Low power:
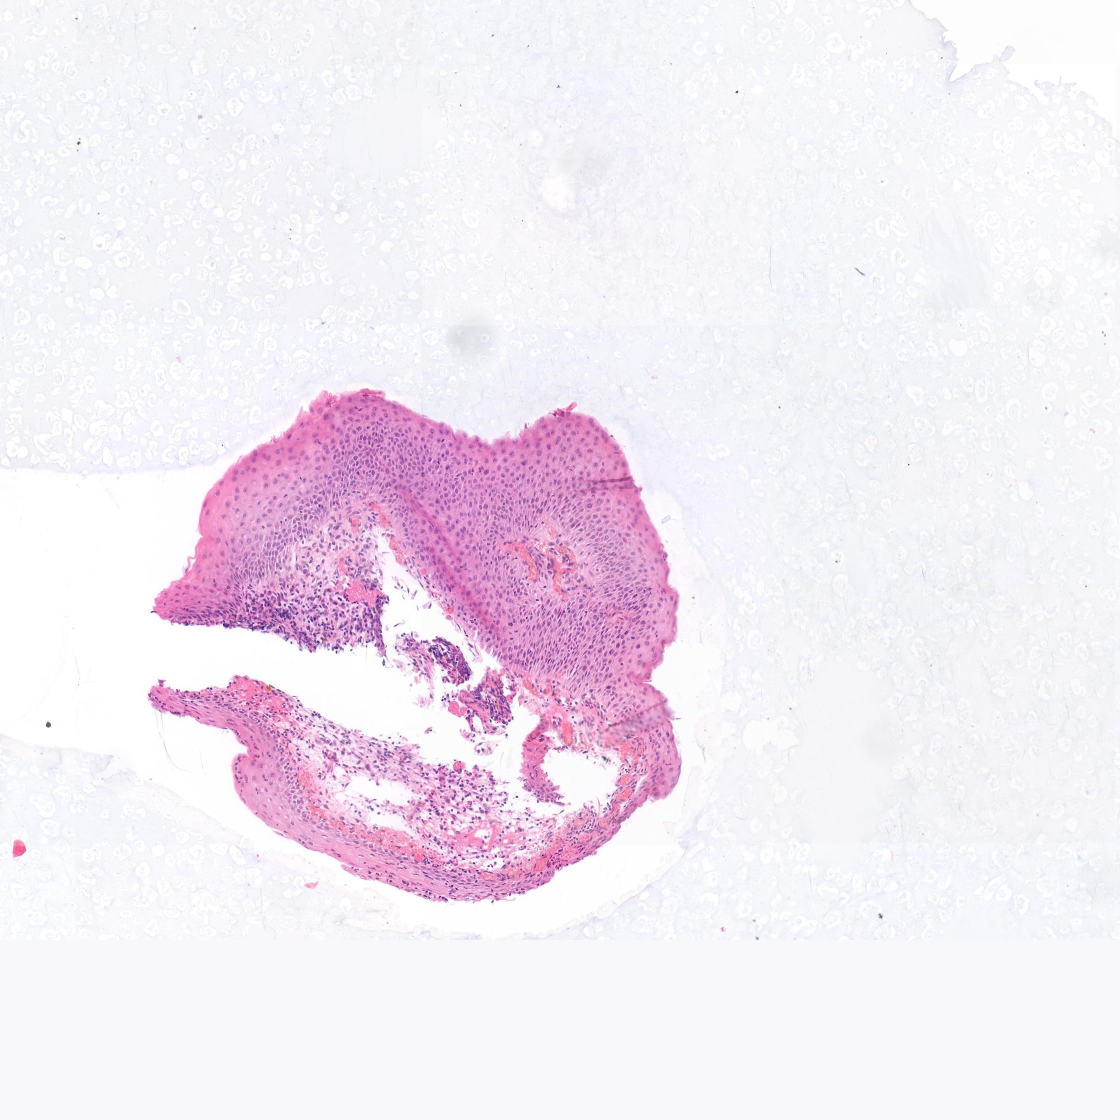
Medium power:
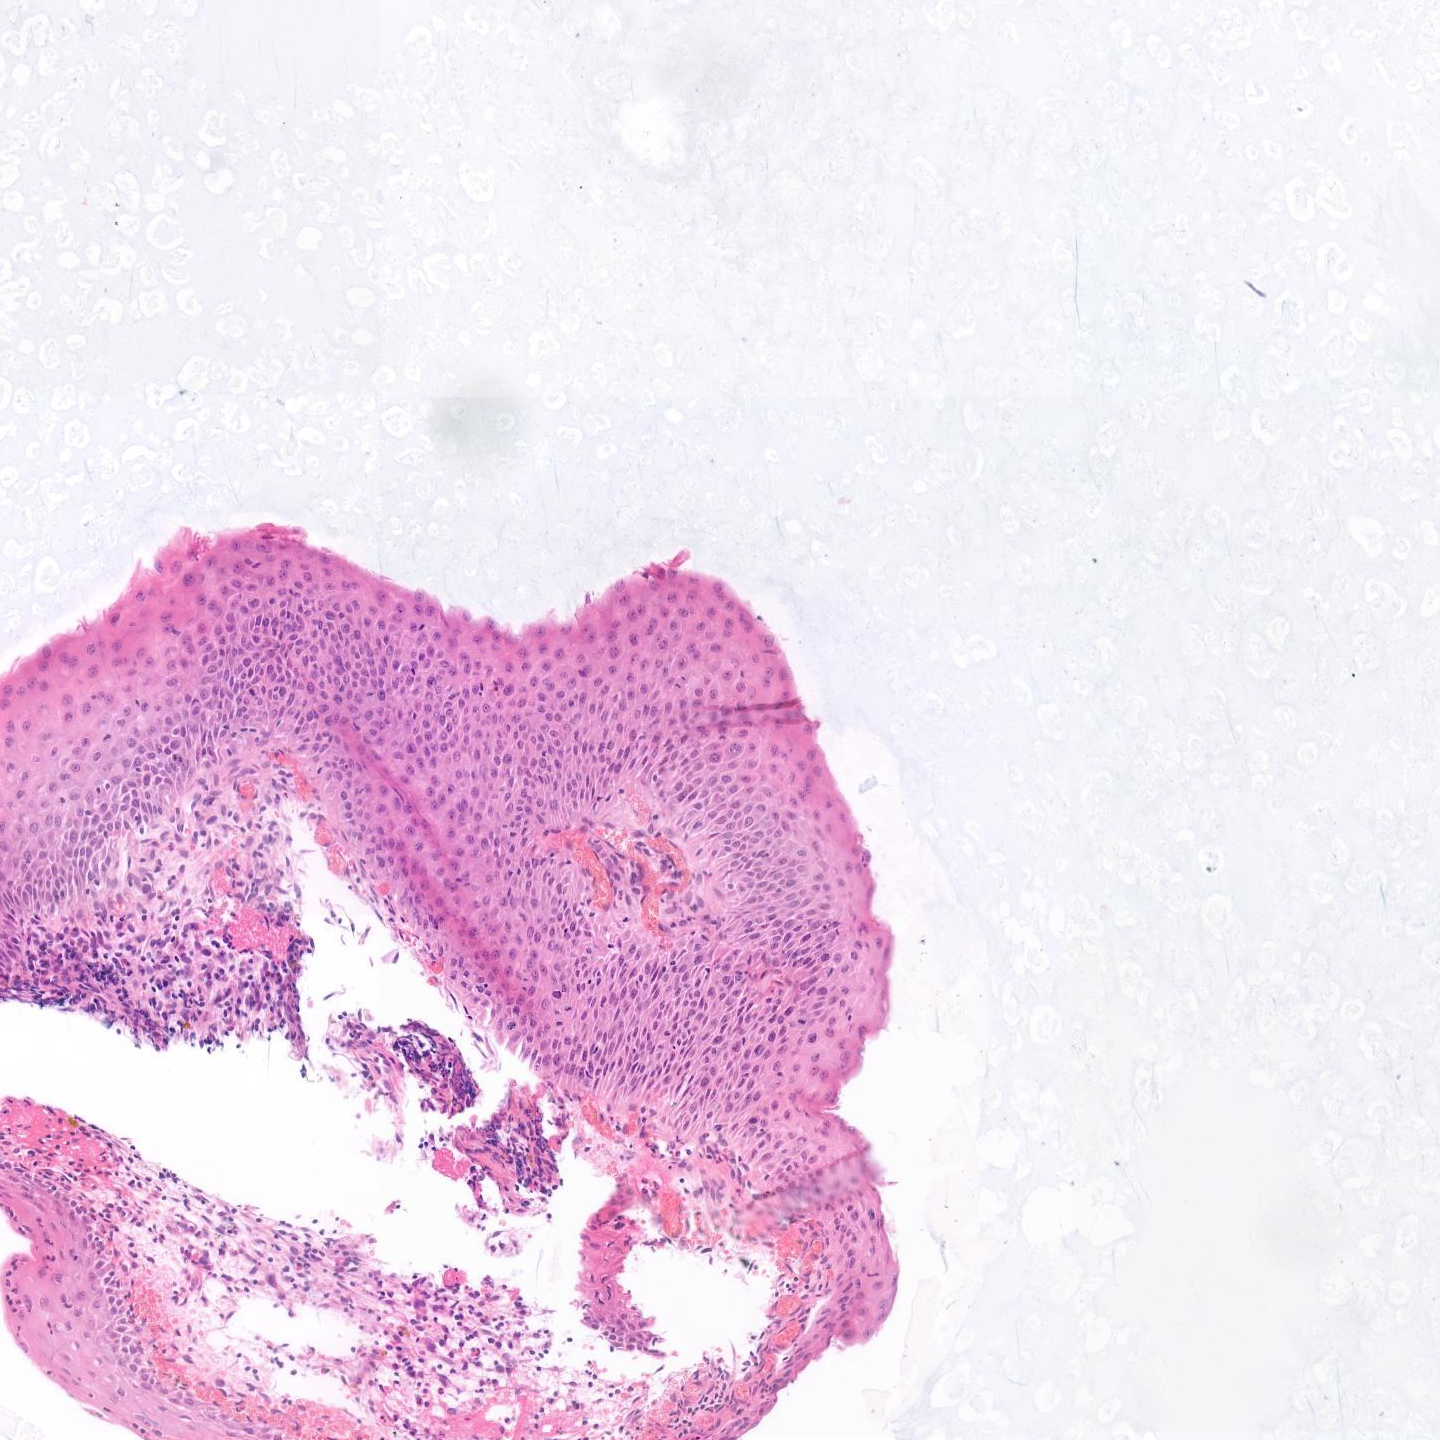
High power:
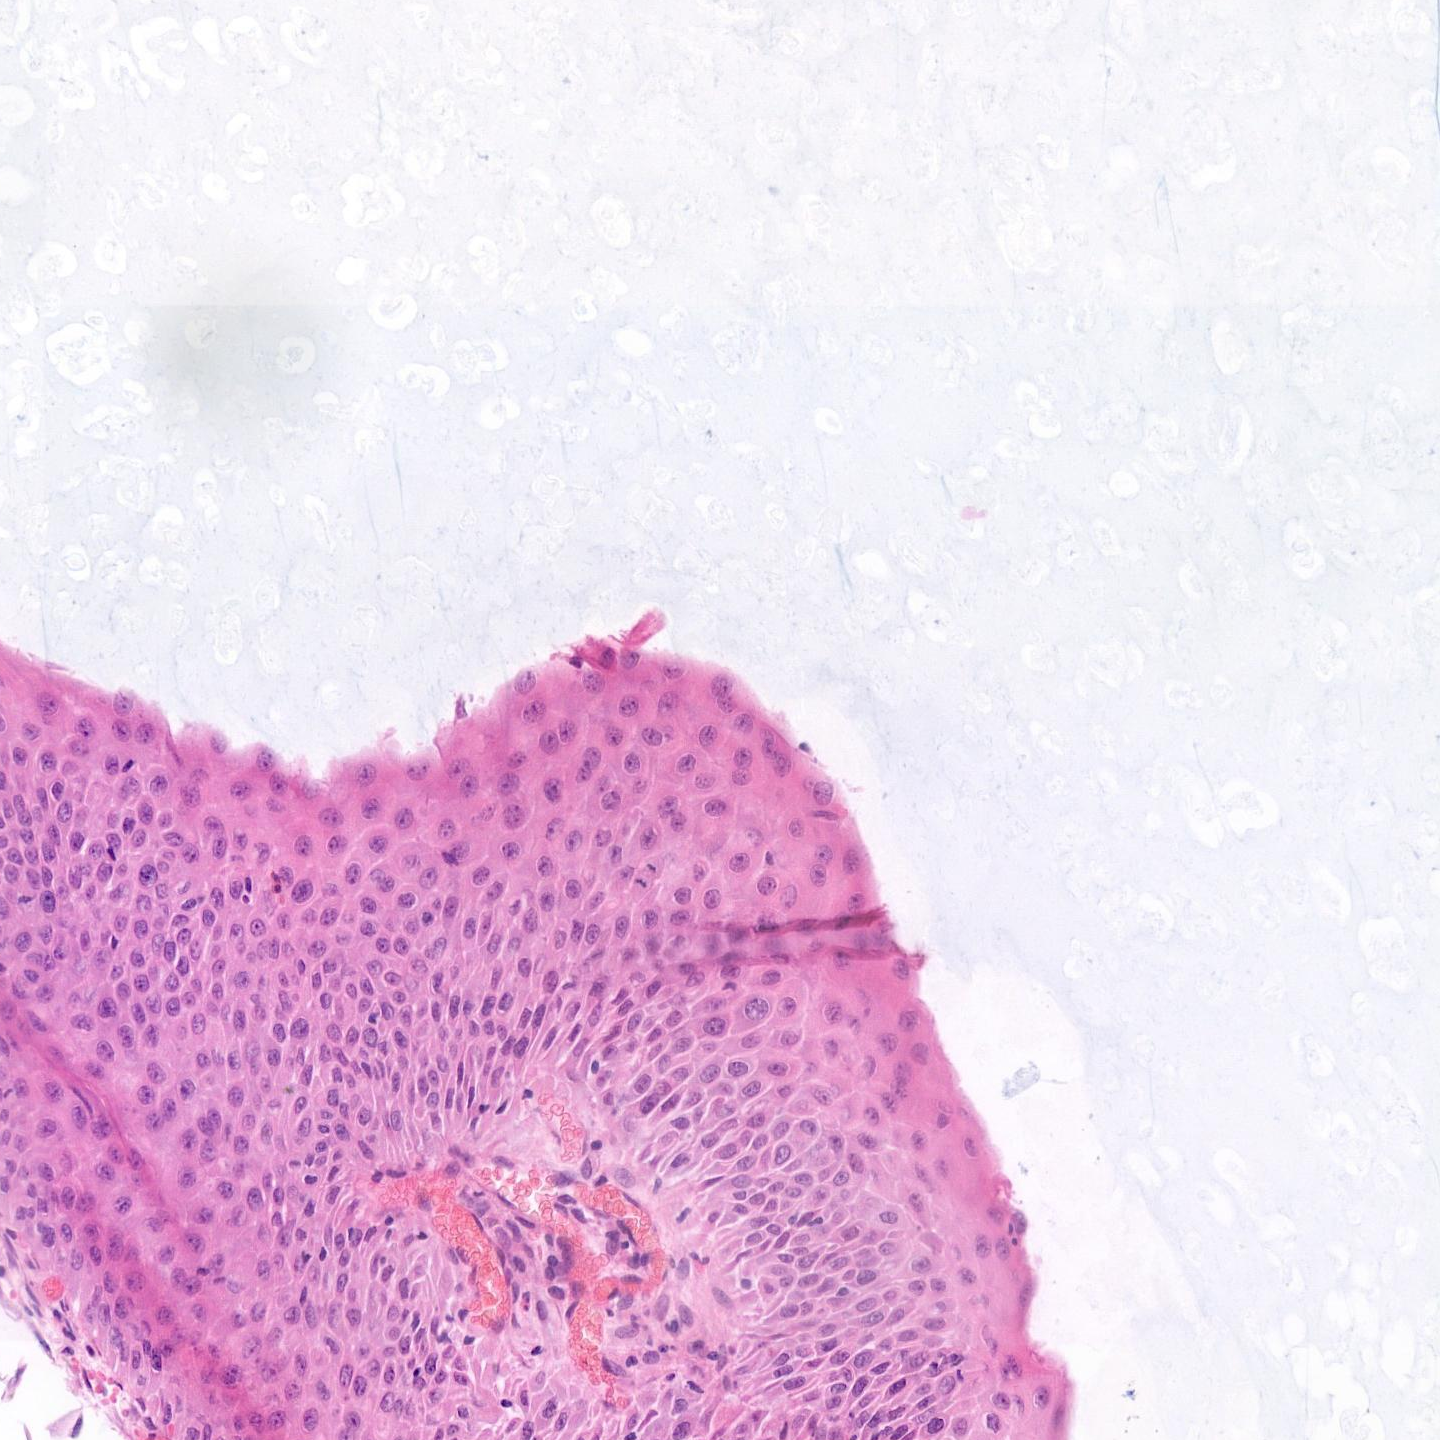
Cervical biopsy.
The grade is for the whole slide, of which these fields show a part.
Most severe finding on the slide: low-grade squamous intraepithelial lesion.